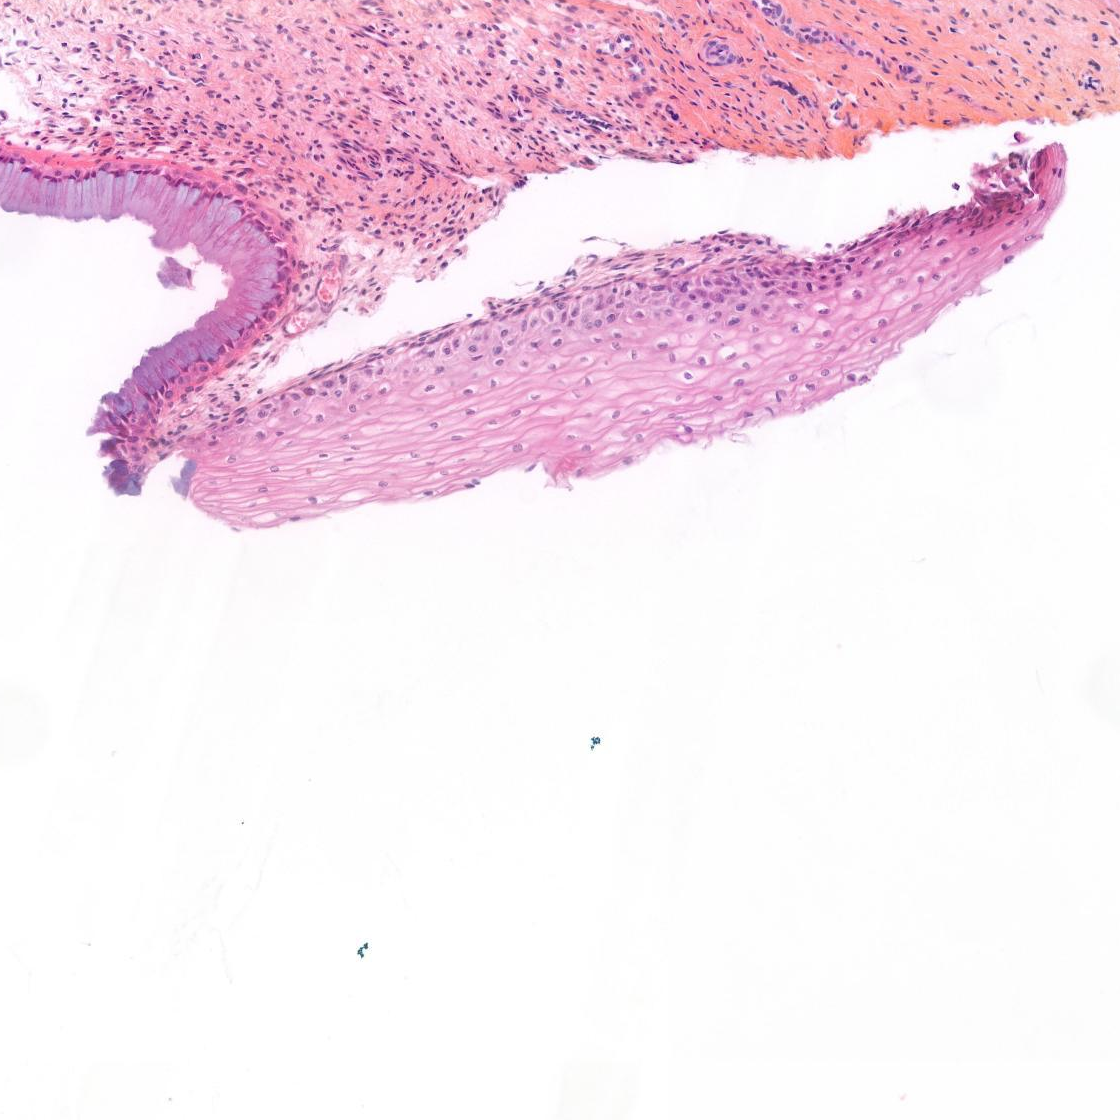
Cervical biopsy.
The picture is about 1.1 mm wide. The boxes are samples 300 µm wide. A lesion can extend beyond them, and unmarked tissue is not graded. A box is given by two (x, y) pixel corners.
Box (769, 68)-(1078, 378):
Benign.
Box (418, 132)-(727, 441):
Benign.
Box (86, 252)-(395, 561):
Benign.